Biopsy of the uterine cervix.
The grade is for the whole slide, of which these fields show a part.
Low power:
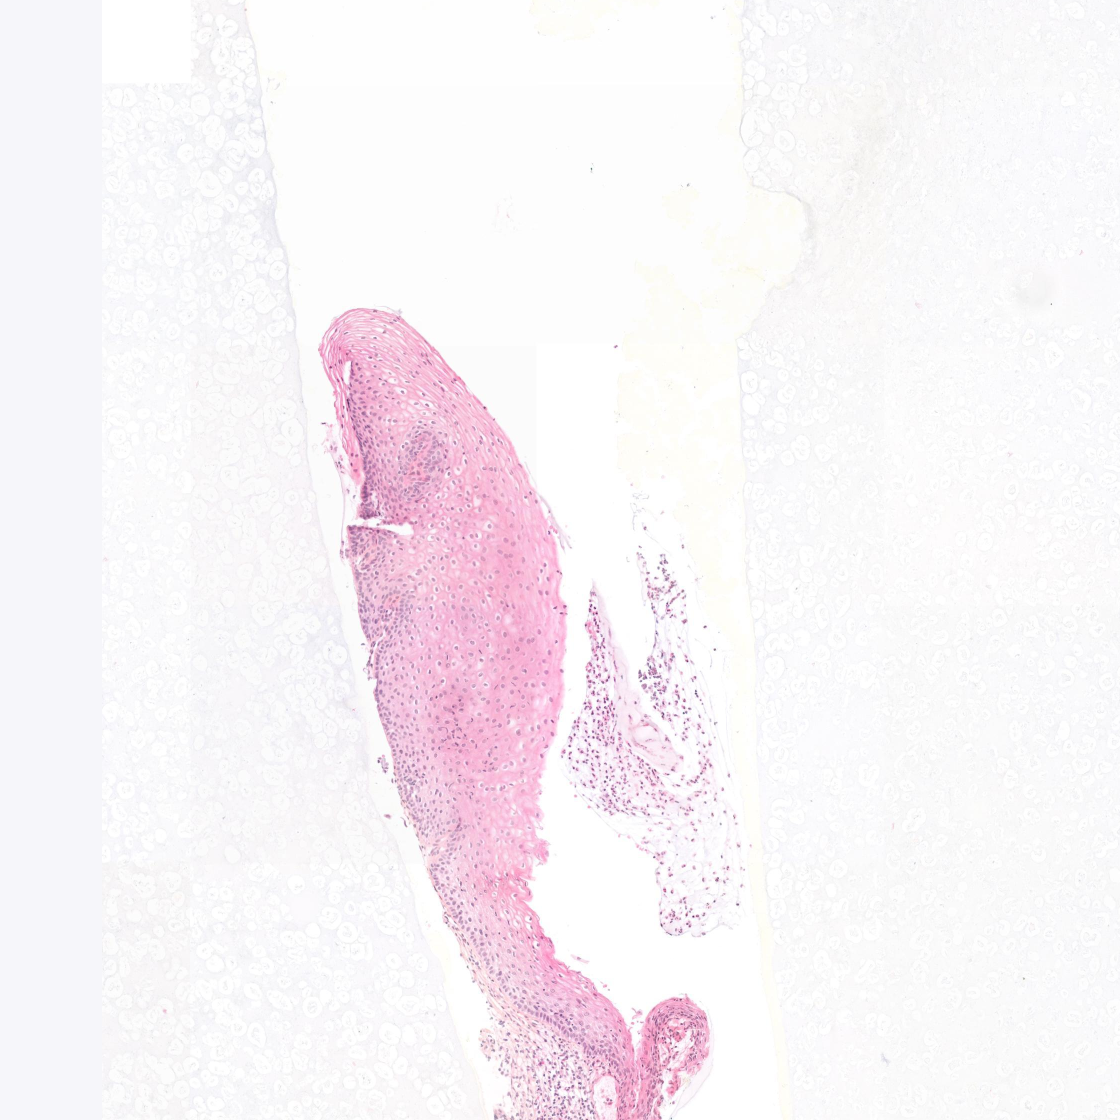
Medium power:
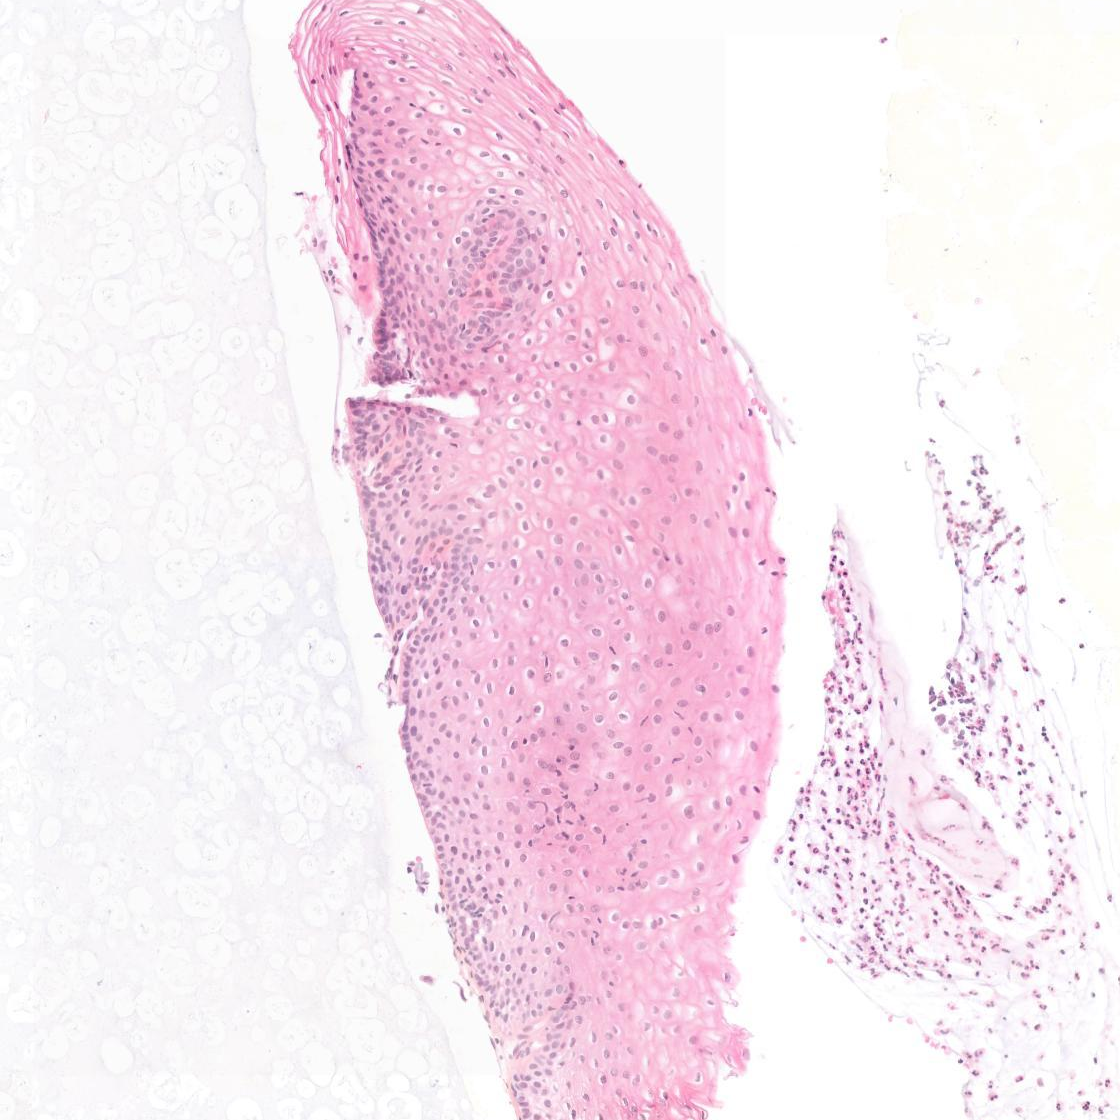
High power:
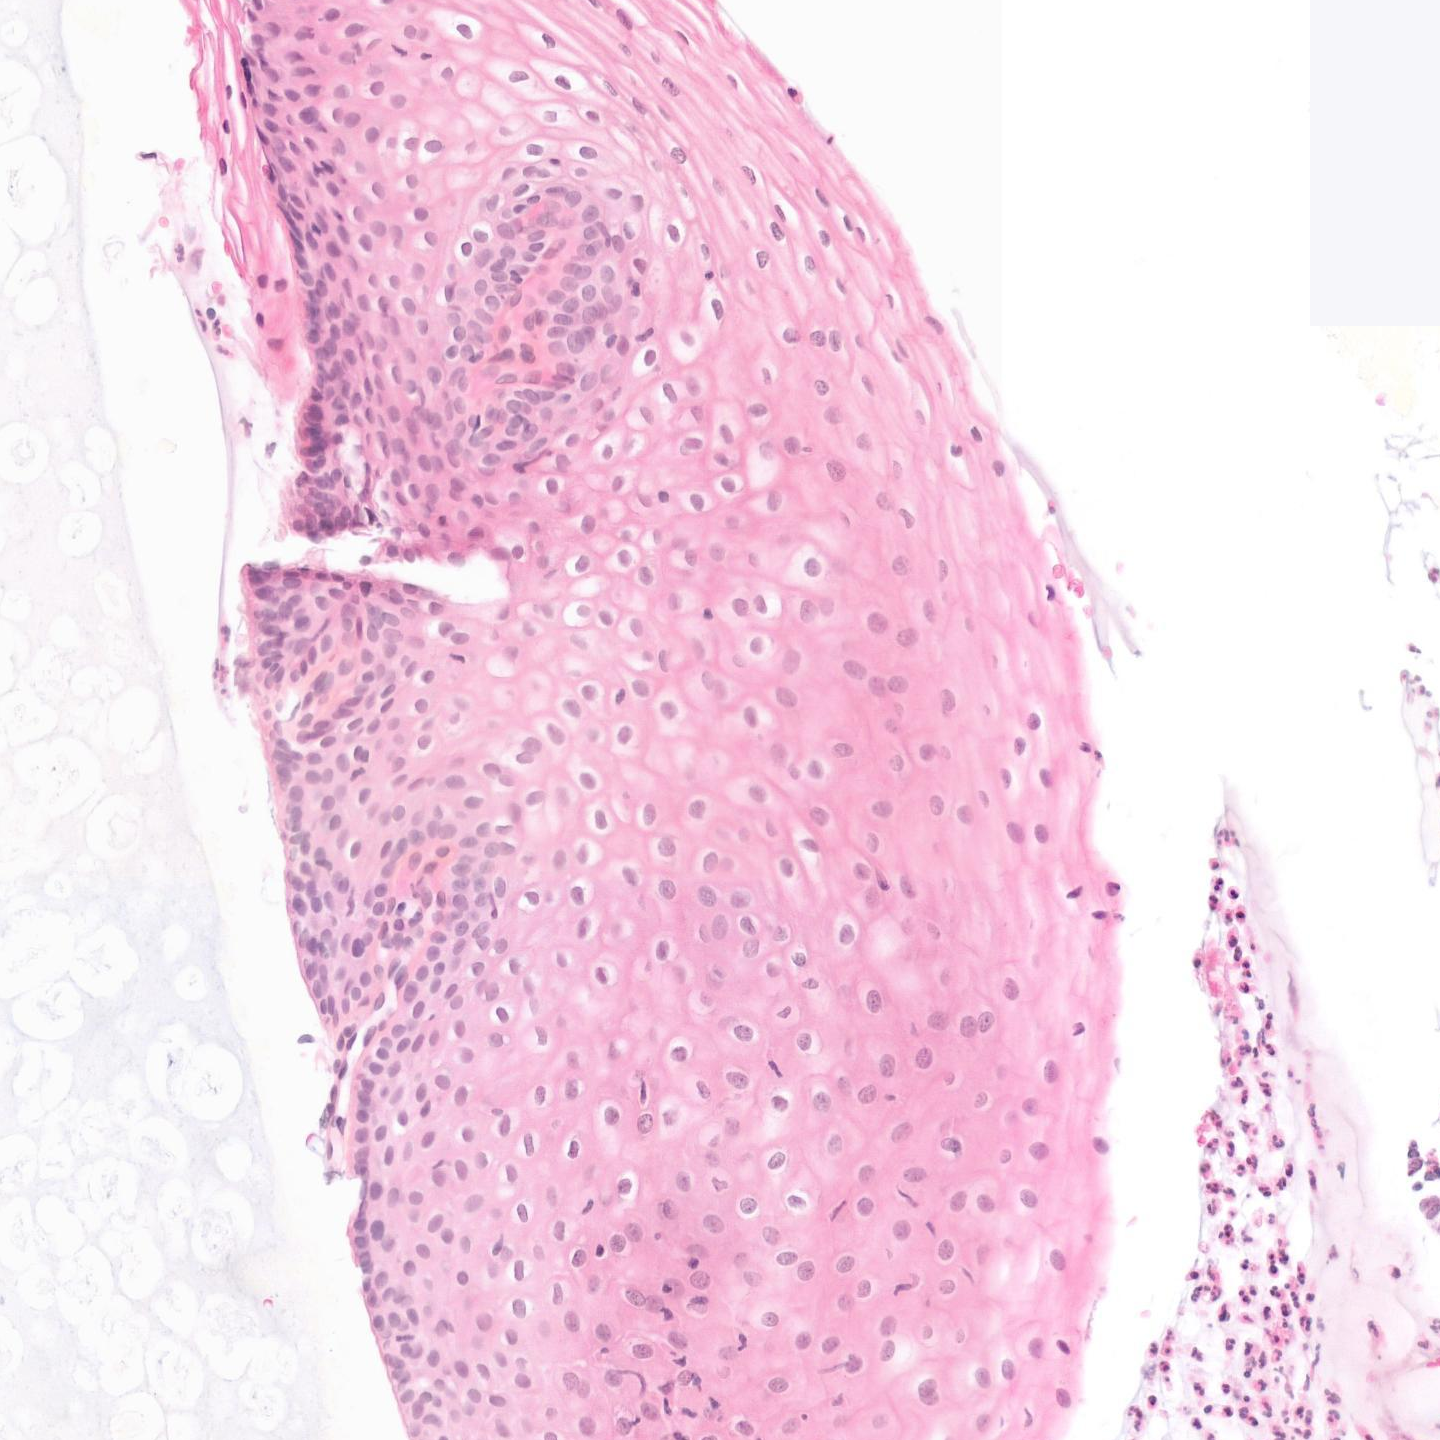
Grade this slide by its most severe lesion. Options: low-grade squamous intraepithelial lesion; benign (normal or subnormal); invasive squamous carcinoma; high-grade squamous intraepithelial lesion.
Low-grade squamous intraepithelial lesion.